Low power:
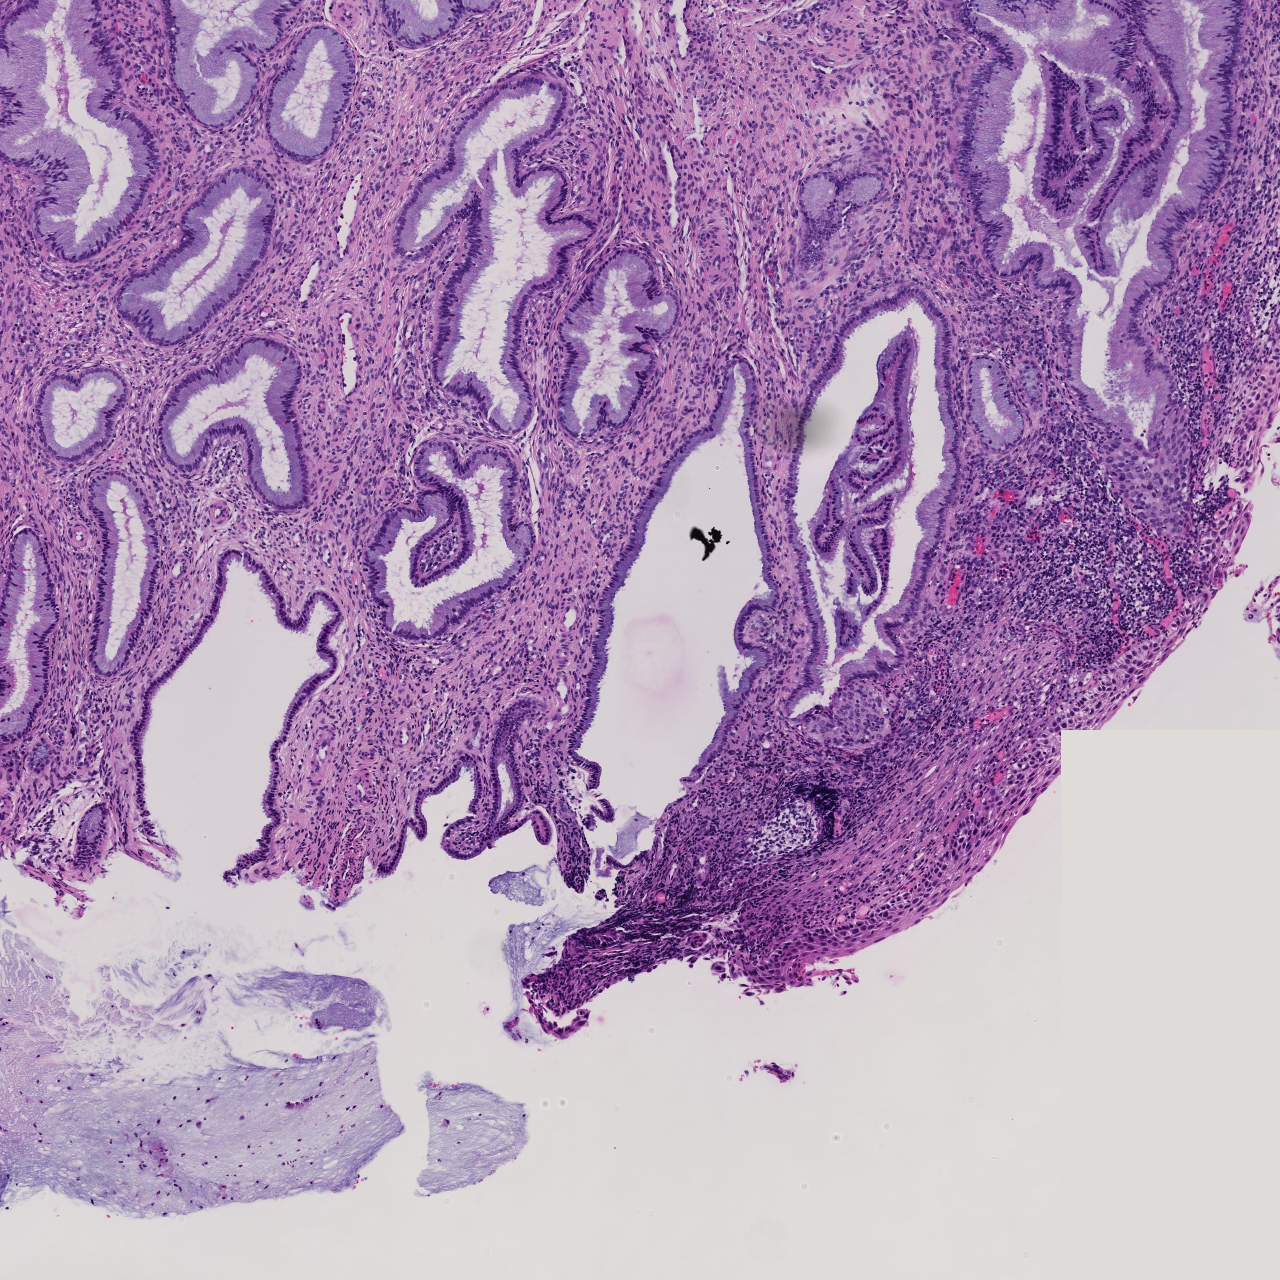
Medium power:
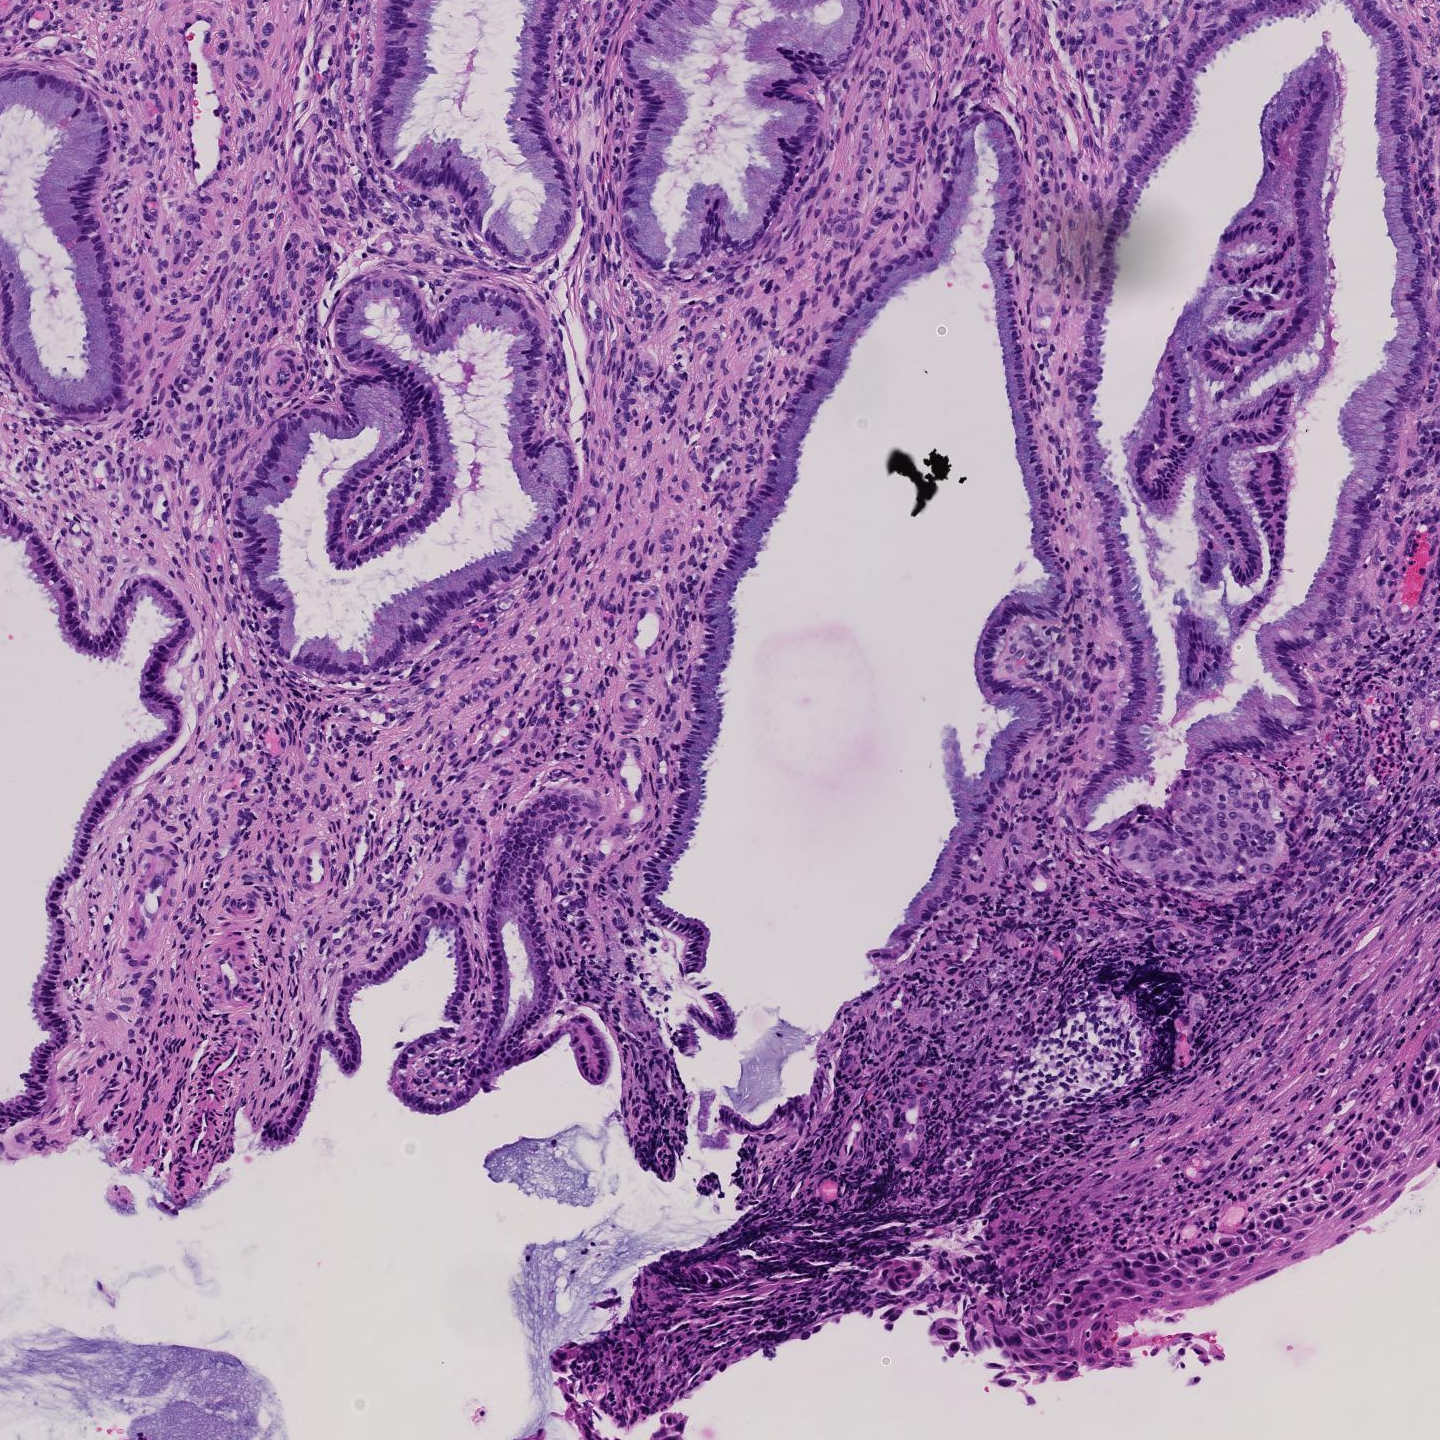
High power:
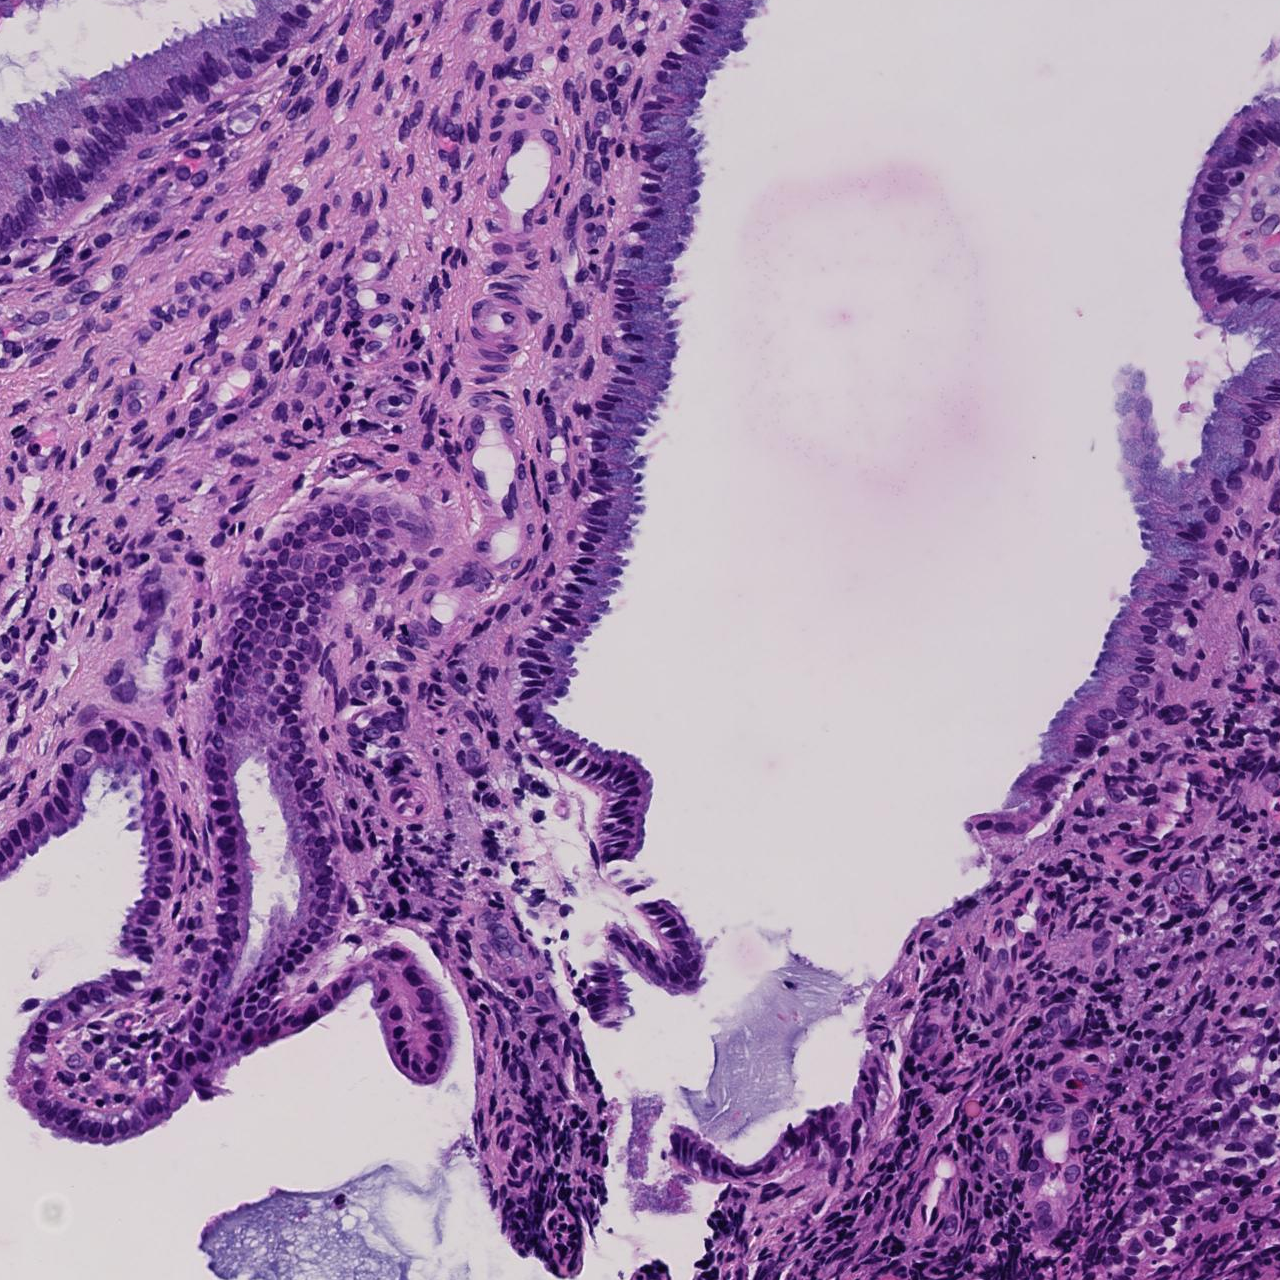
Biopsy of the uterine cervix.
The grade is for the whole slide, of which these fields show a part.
Slide grade: benign (normal or subnormal).